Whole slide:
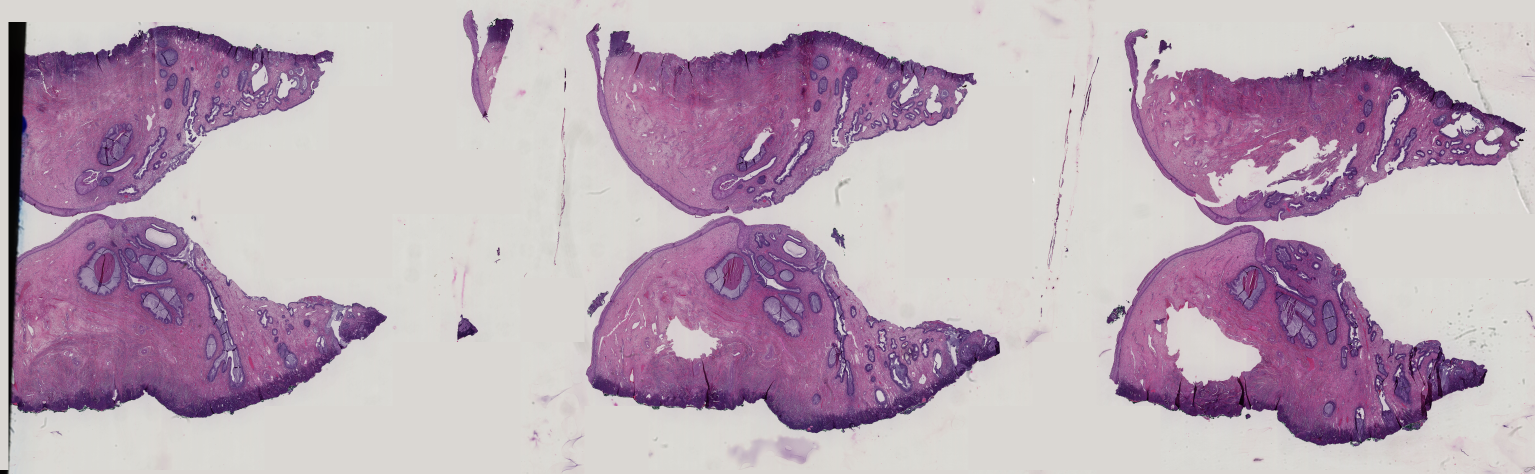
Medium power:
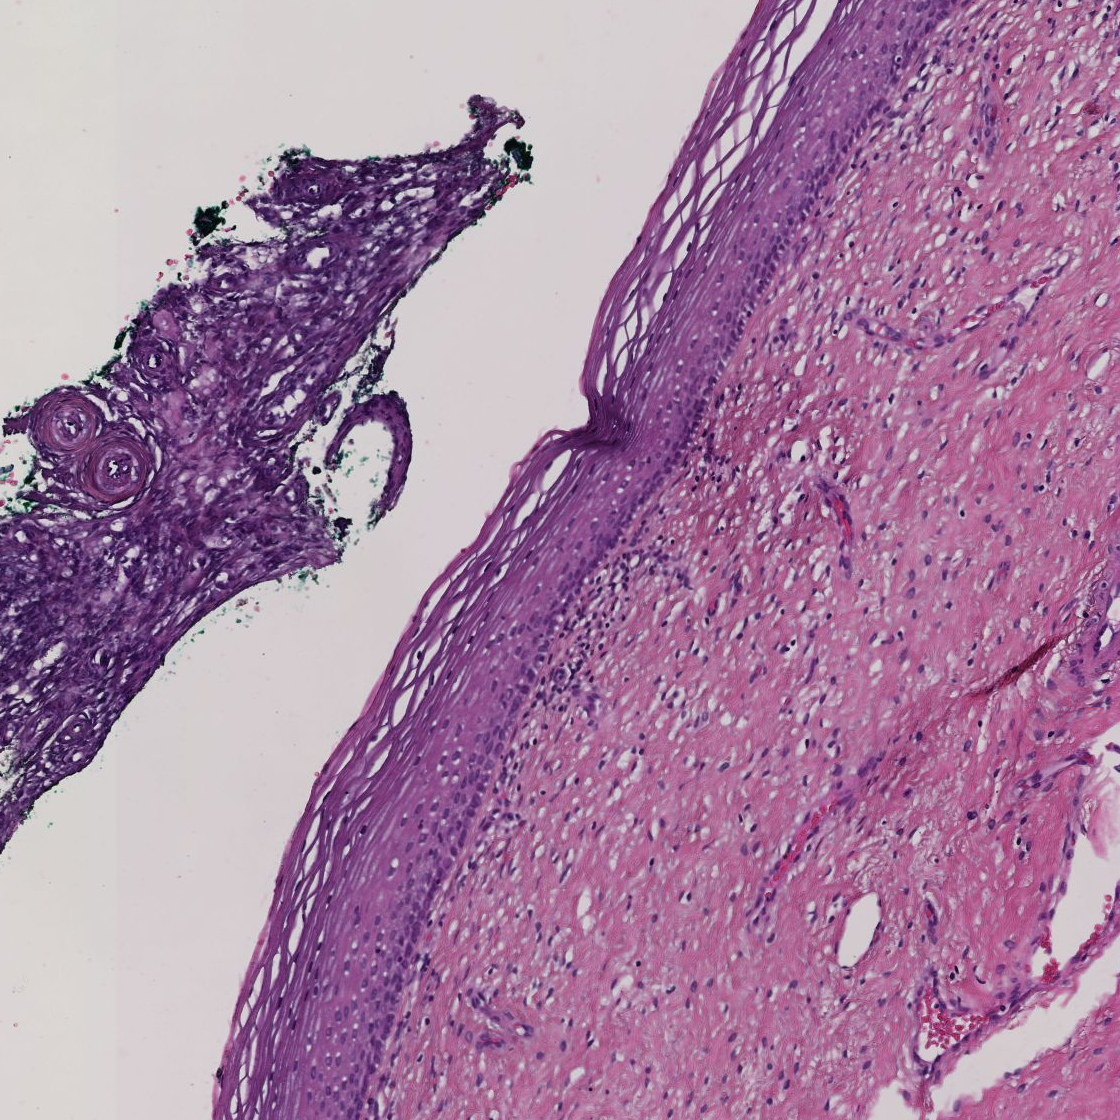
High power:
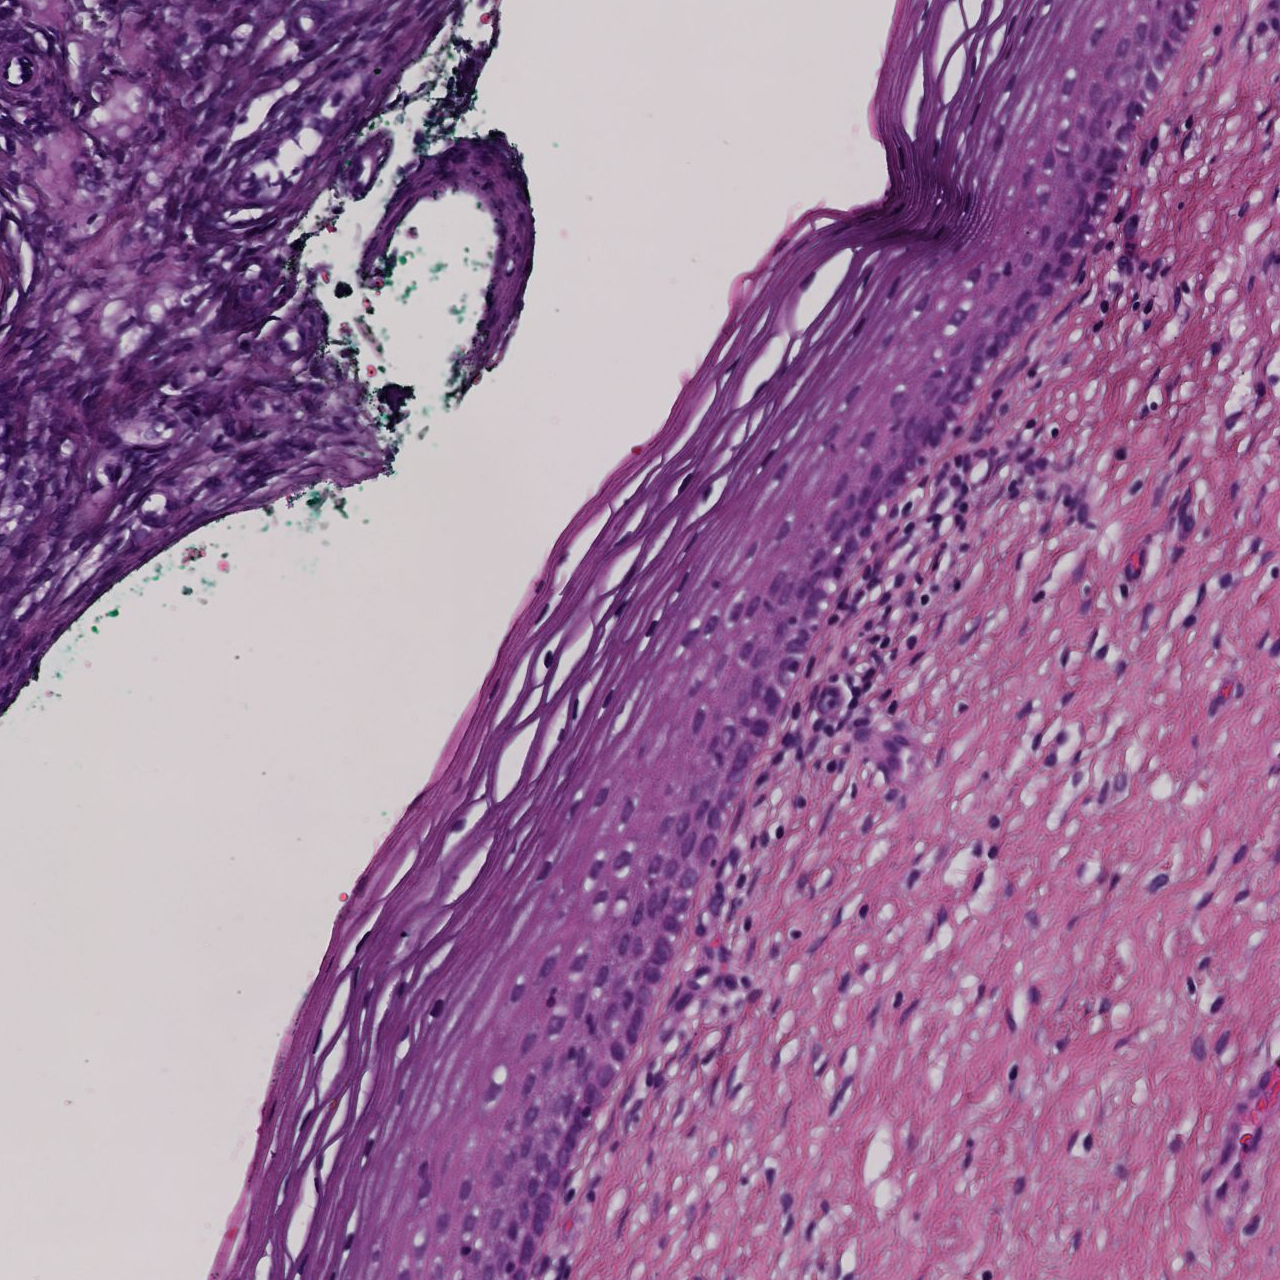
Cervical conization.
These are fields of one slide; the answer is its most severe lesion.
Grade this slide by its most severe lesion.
Most severe finding on the slide: LSIL (low-grade squamous intraepithelial lesion).